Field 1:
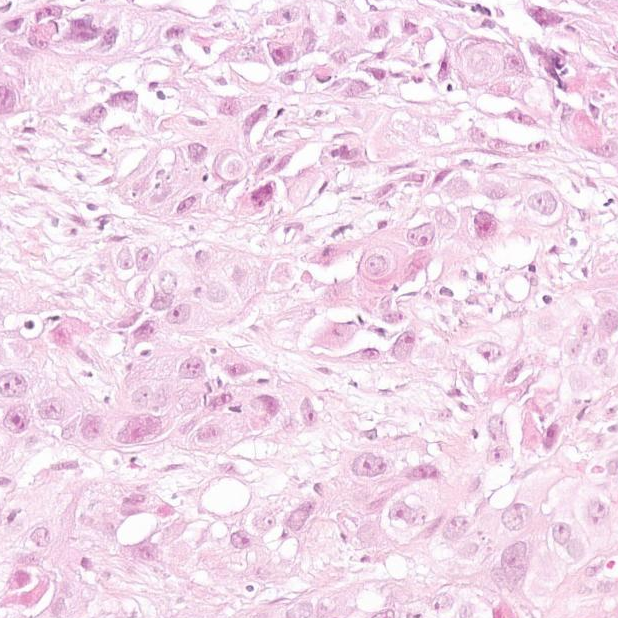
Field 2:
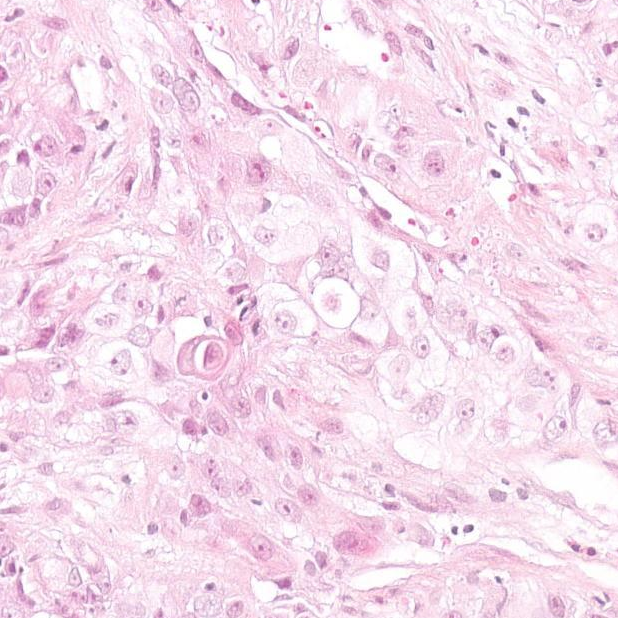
Cervical biopsy.
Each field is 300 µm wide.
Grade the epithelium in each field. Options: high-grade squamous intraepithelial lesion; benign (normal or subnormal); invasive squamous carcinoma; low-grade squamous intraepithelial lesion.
Field 1: invasive squamous carcinoma.
Field 2: invasive squamous carcinoma.